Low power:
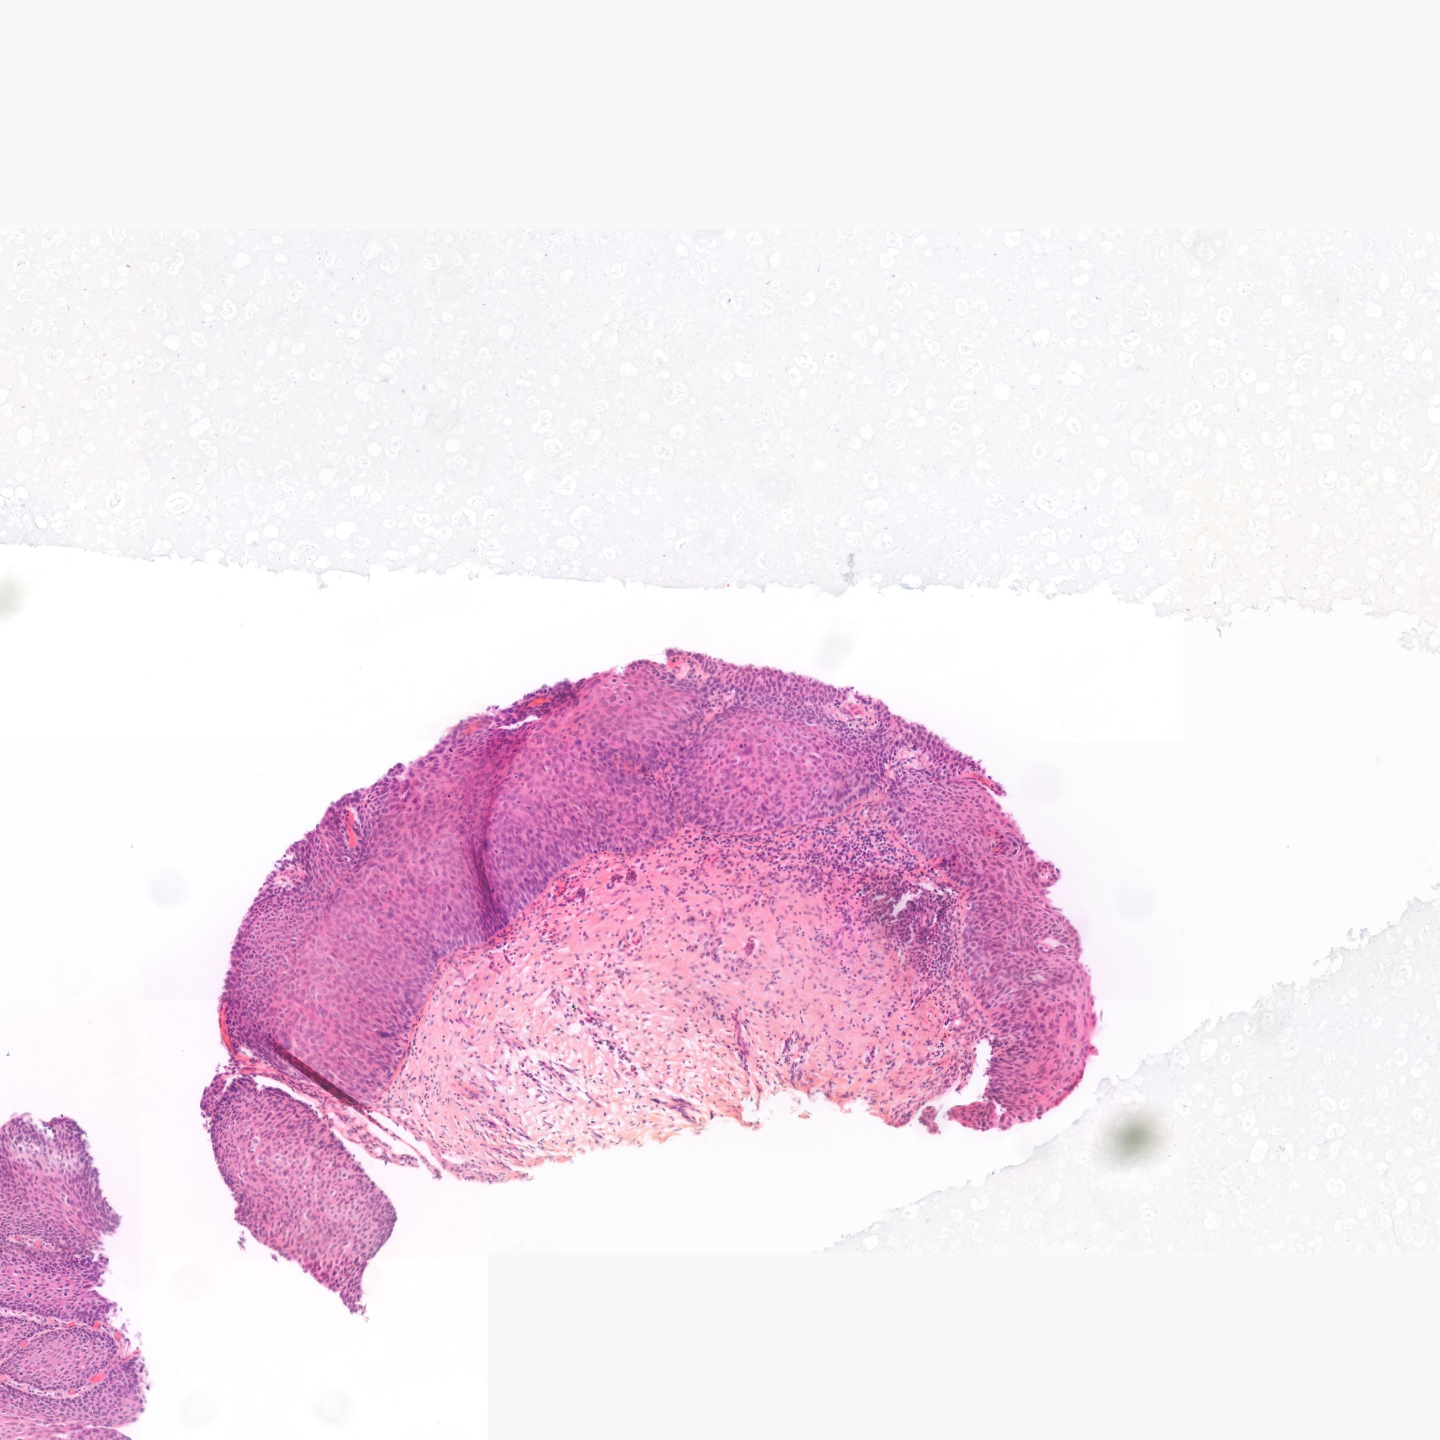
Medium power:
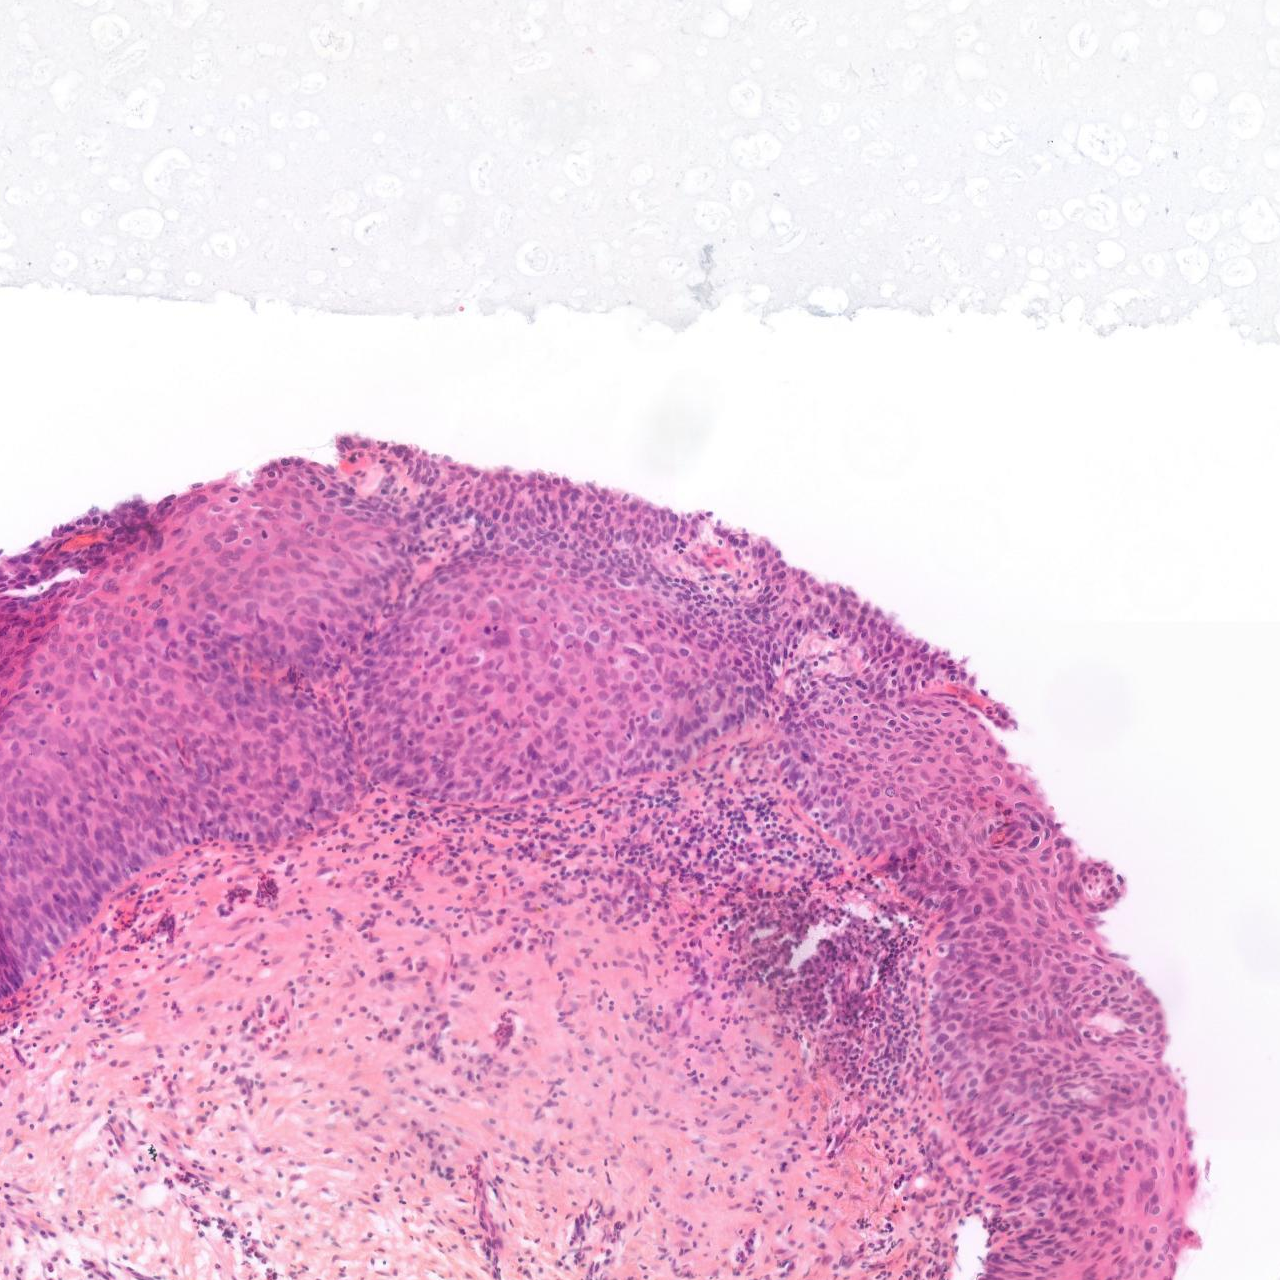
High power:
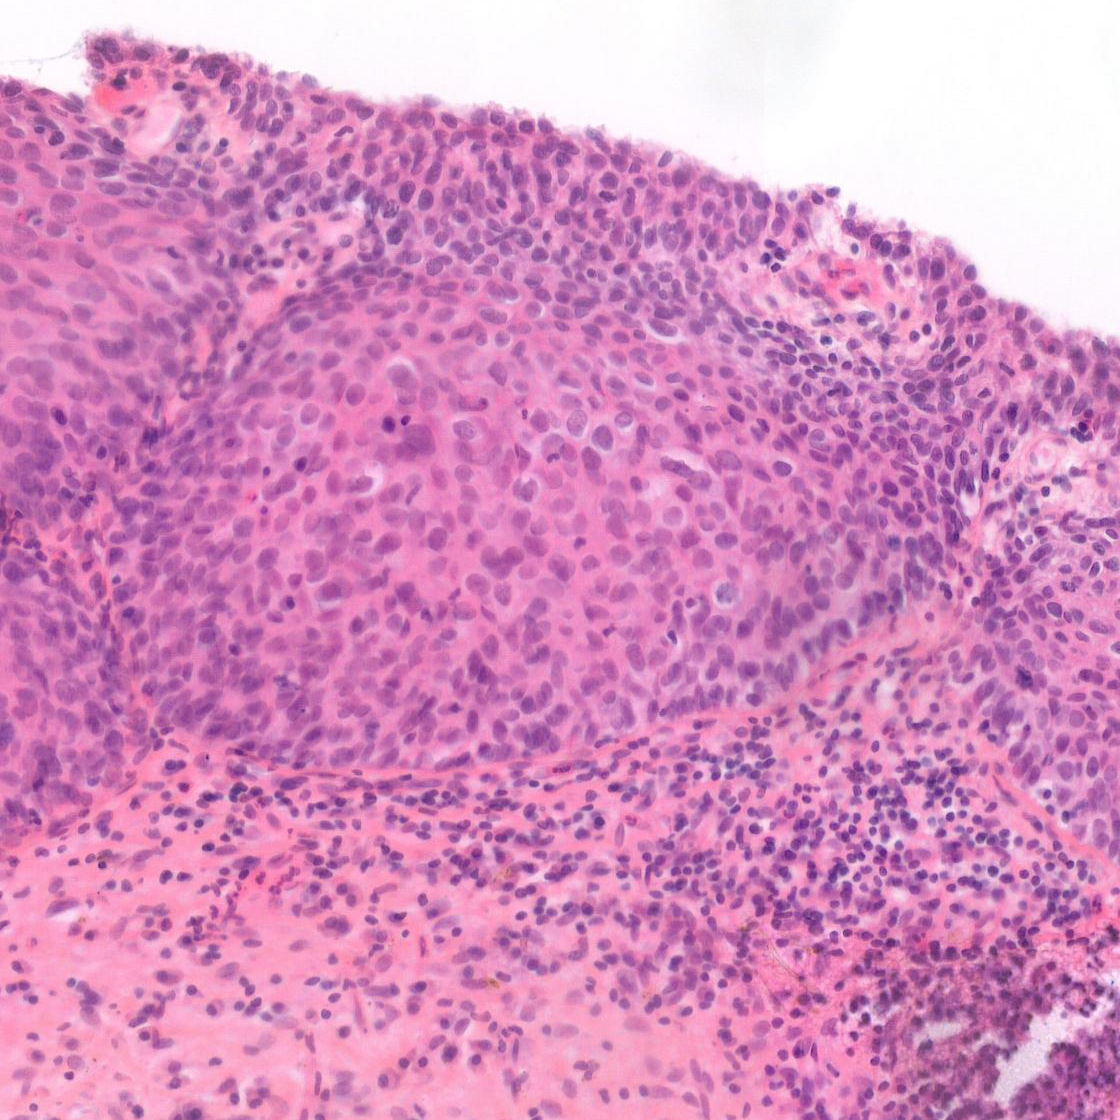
Cervical biopsy.
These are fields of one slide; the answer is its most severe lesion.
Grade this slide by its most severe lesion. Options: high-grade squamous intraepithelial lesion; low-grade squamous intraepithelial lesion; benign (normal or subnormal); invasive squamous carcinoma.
High-grade squamous intraepithelial lesion.